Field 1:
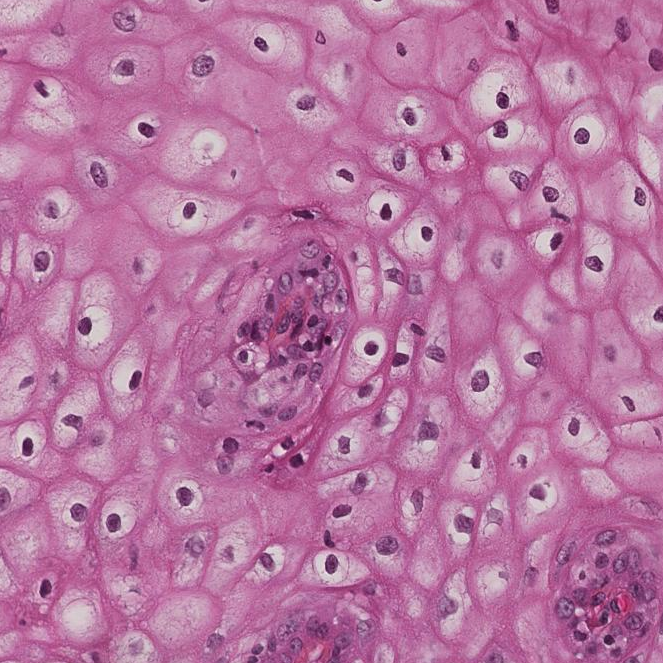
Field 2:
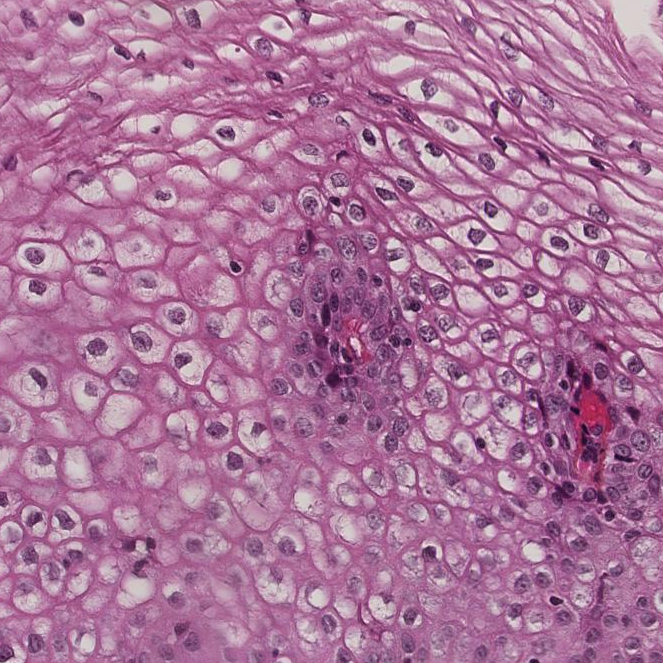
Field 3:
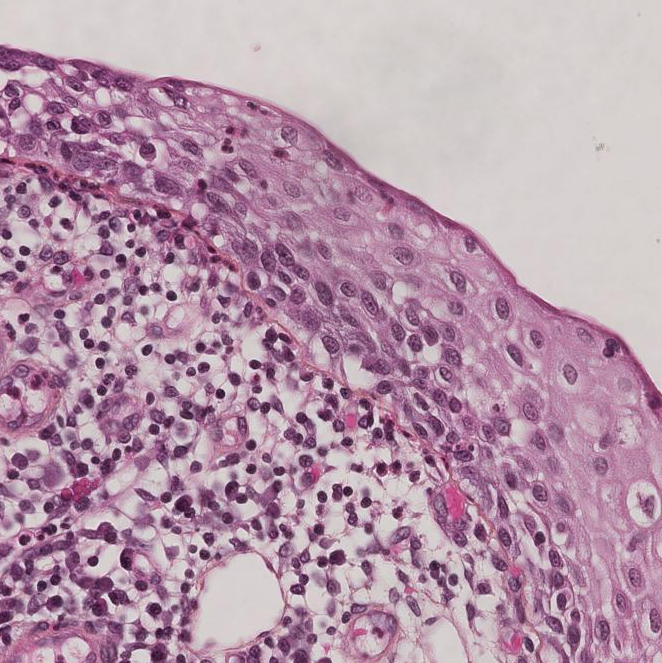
Cervical biopsy.
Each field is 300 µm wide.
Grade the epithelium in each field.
Field 1: benign (normal or subnormal).
Field 2: benign (normal or subnormal).
Field 3: benign (normal or subnormal).